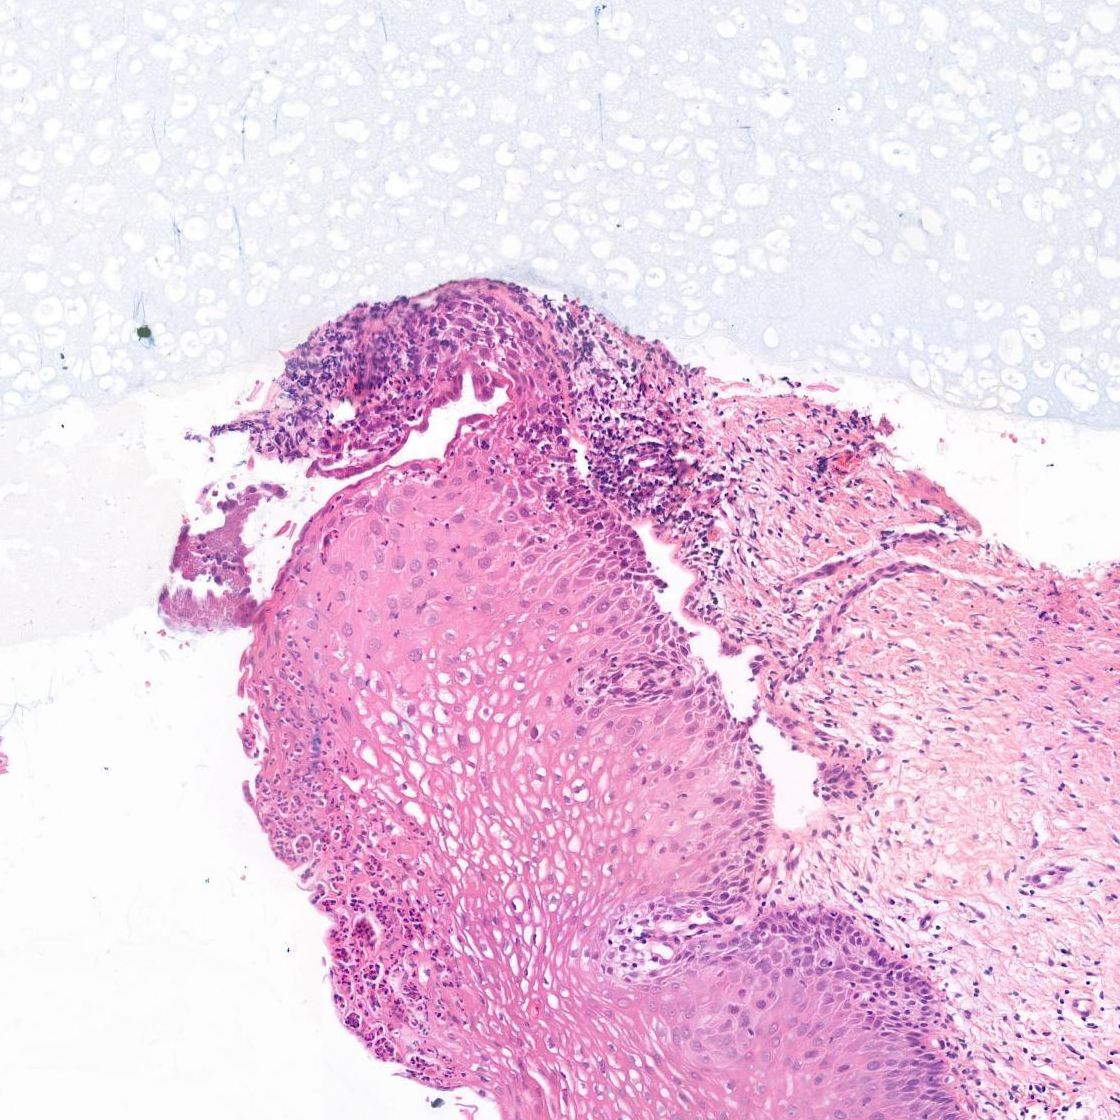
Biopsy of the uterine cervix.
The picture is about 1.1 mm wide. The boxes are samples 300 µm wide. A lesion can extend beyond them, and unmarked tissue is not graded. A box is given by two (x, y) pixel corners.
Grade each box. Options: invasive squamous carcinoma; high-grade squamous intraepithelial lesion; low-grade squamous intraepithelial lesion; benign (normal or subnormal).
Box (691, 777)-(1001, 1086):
Low-grade squamous intraepithelial lesion.
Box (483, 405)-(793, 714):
Low-grade squamous intraepithelial lesion.